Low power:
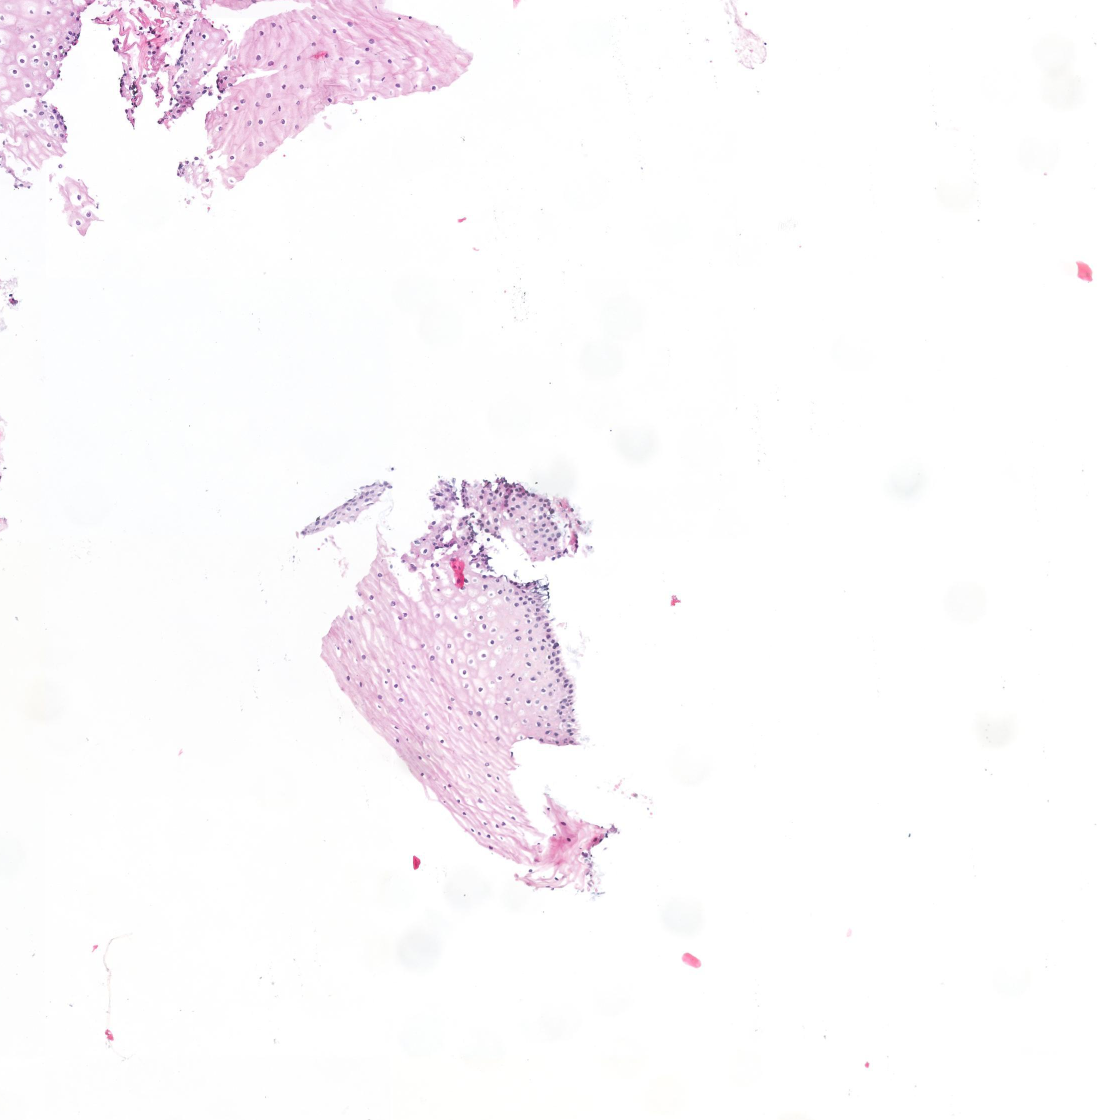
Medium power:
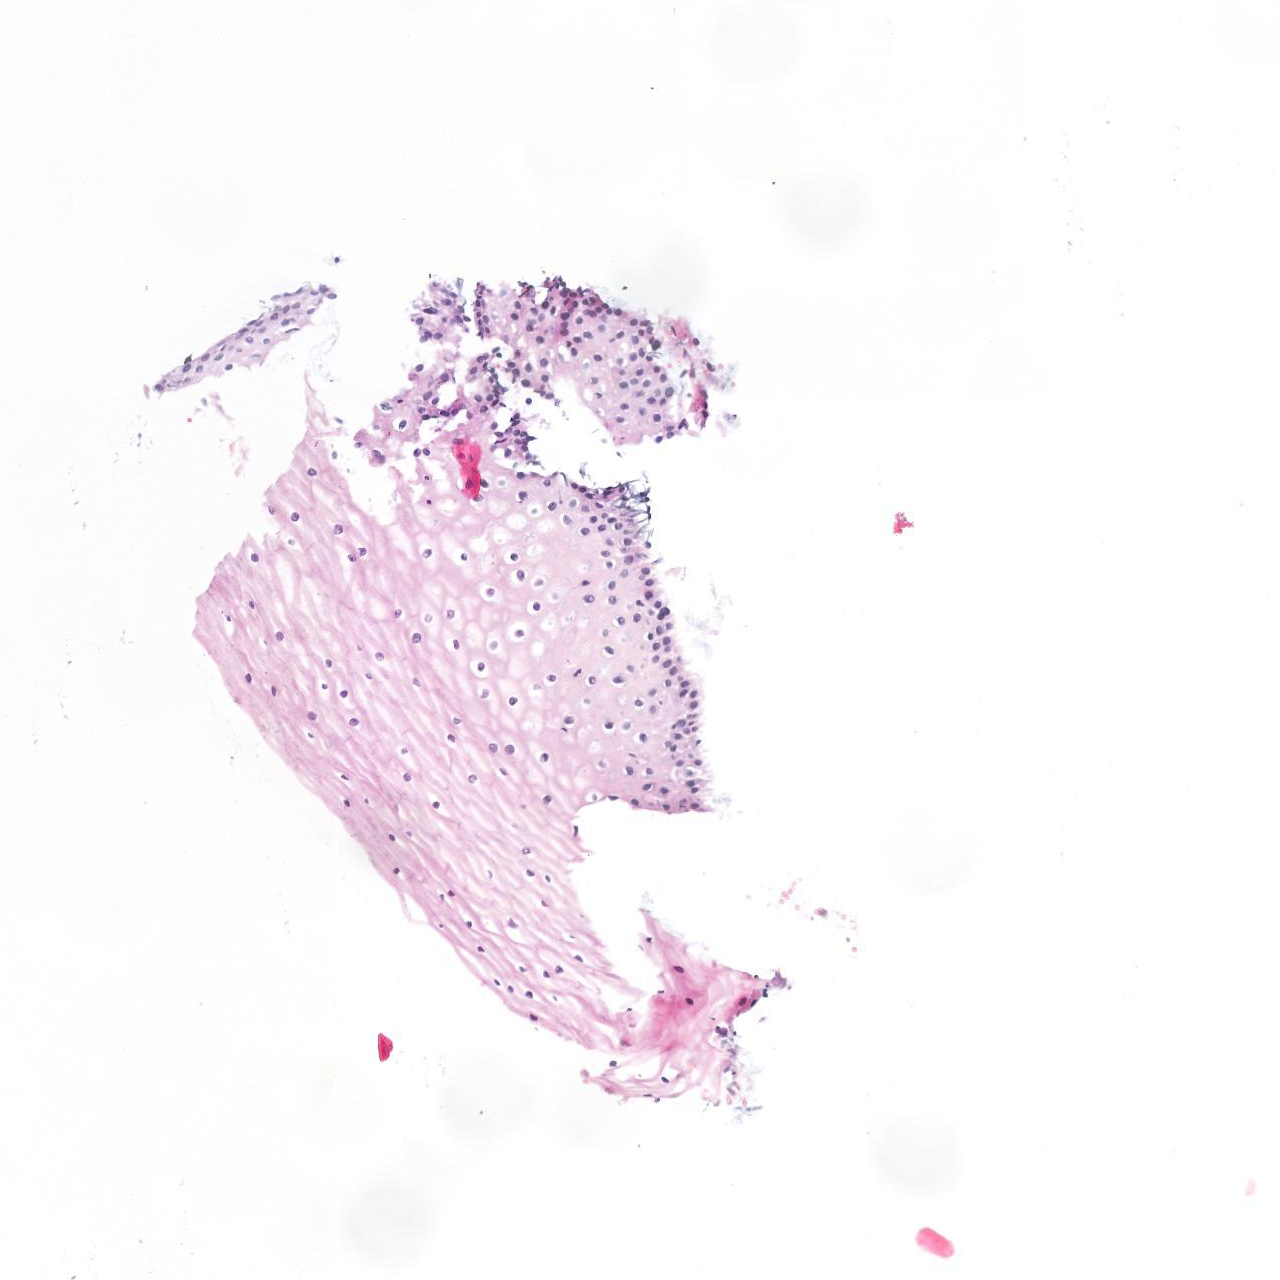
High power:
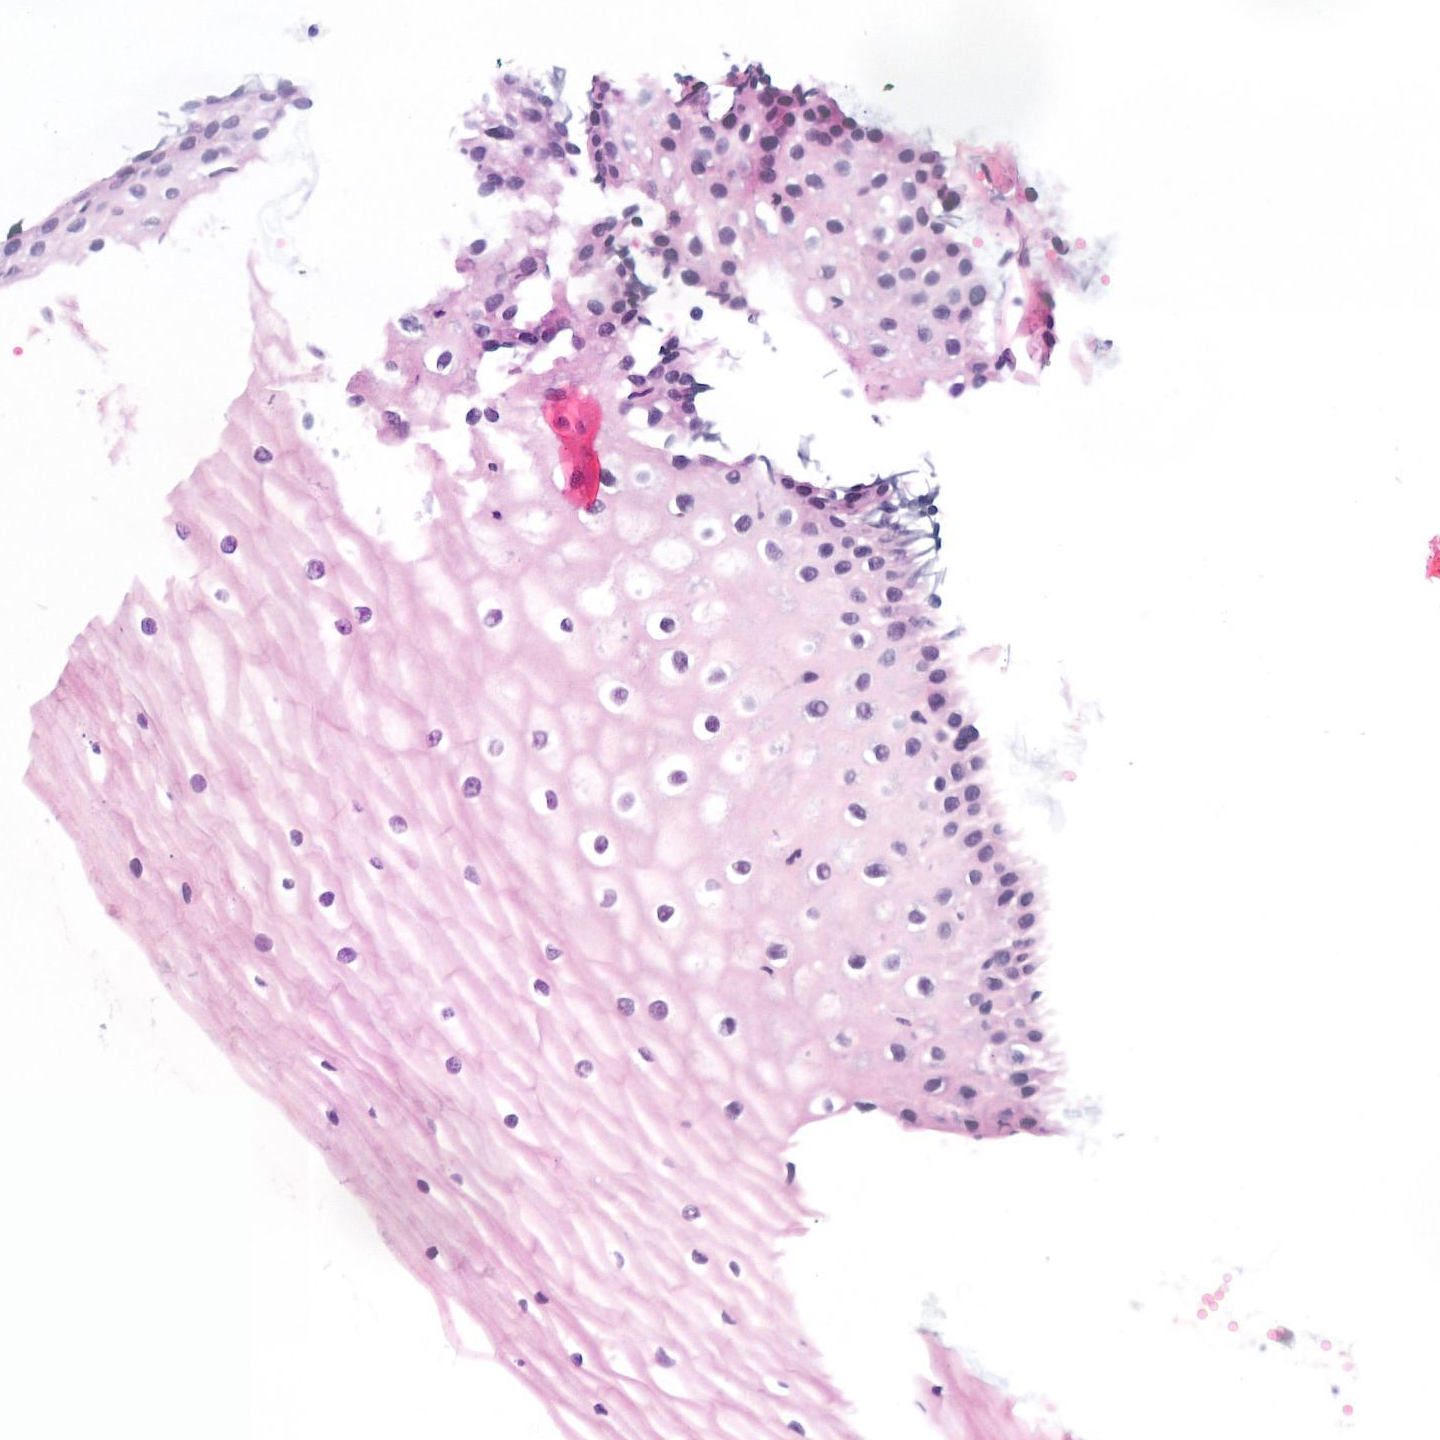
Cervical biopsy.
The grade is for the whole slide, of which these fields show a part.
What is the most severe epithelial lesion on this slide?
Benign.